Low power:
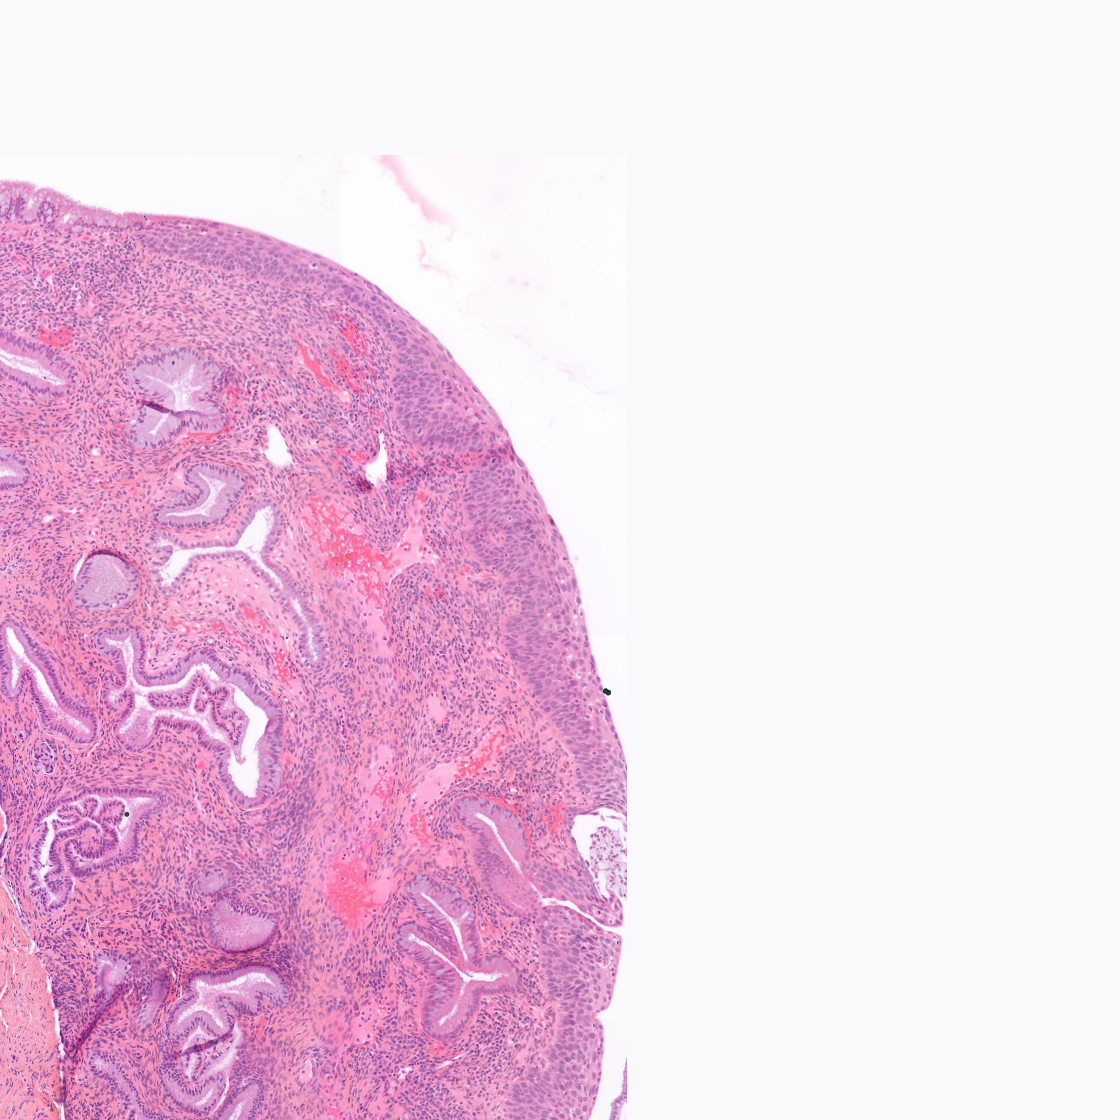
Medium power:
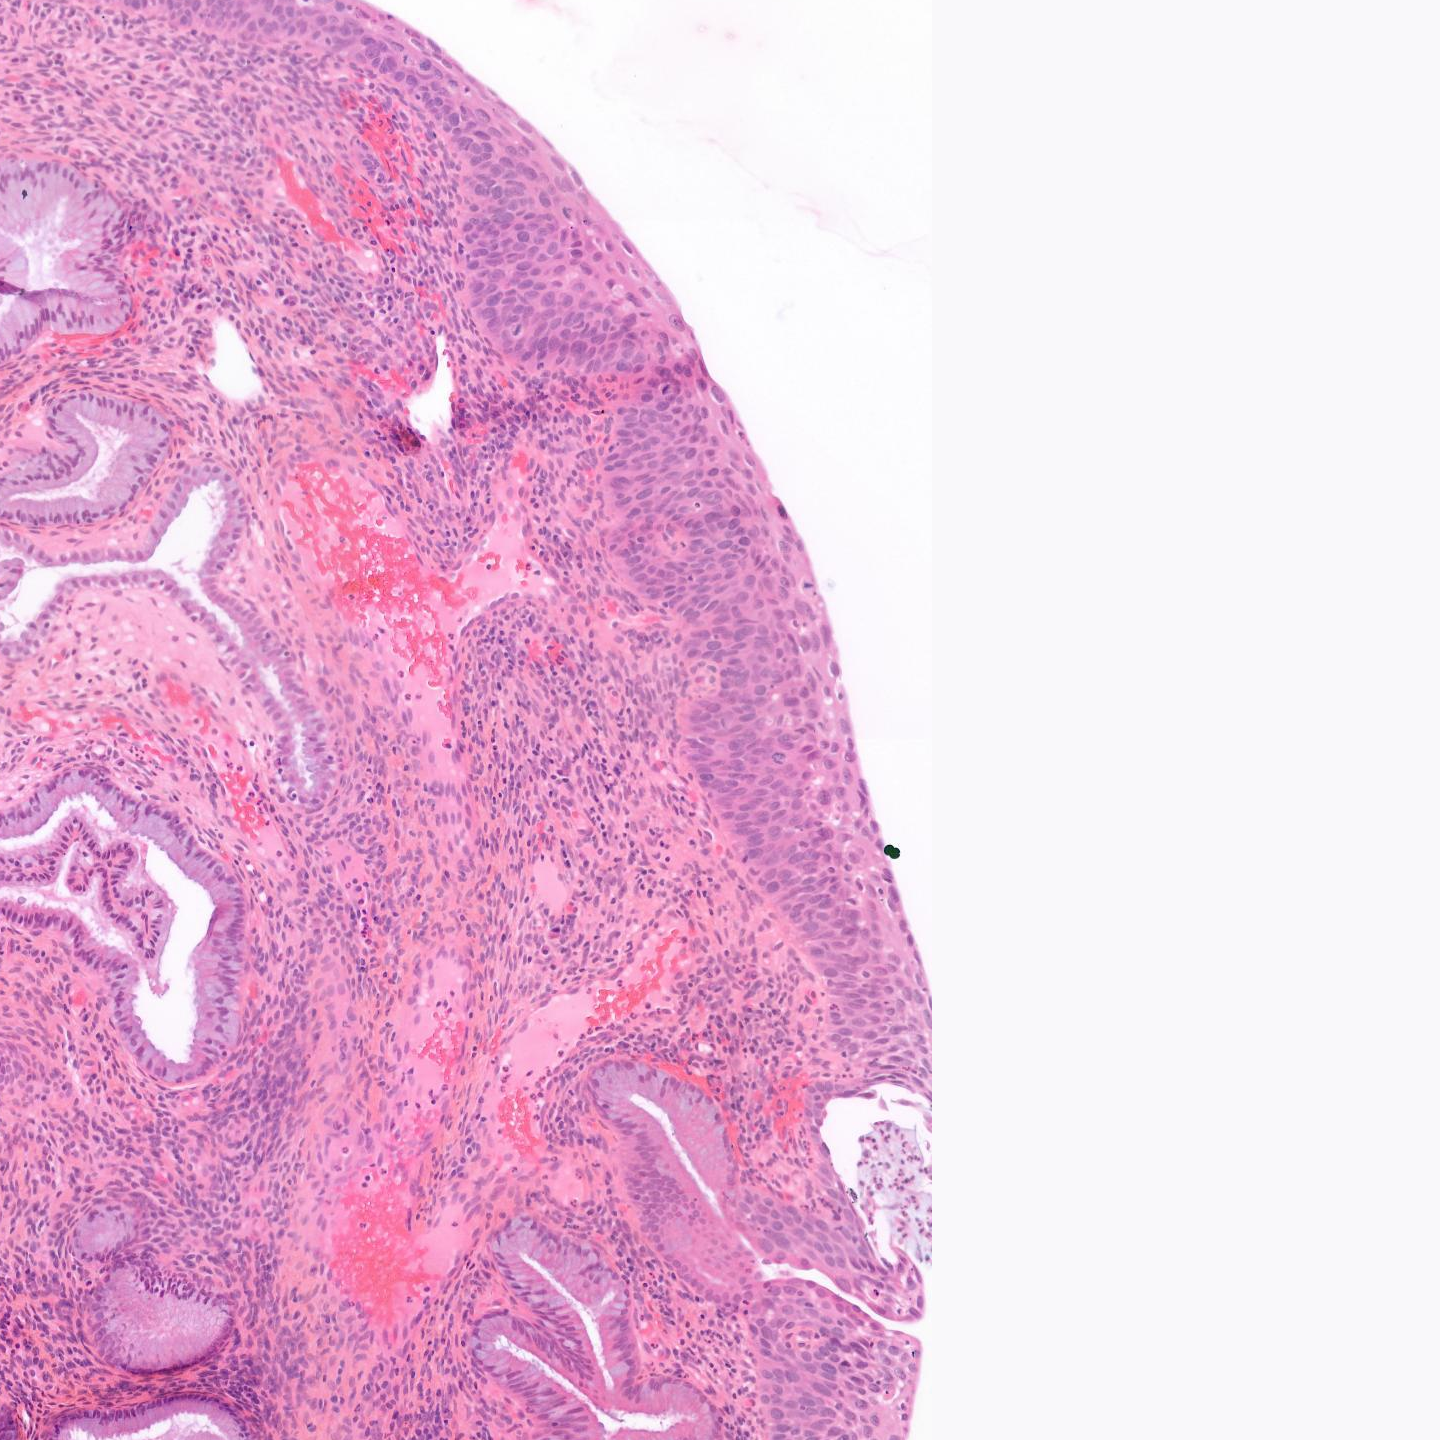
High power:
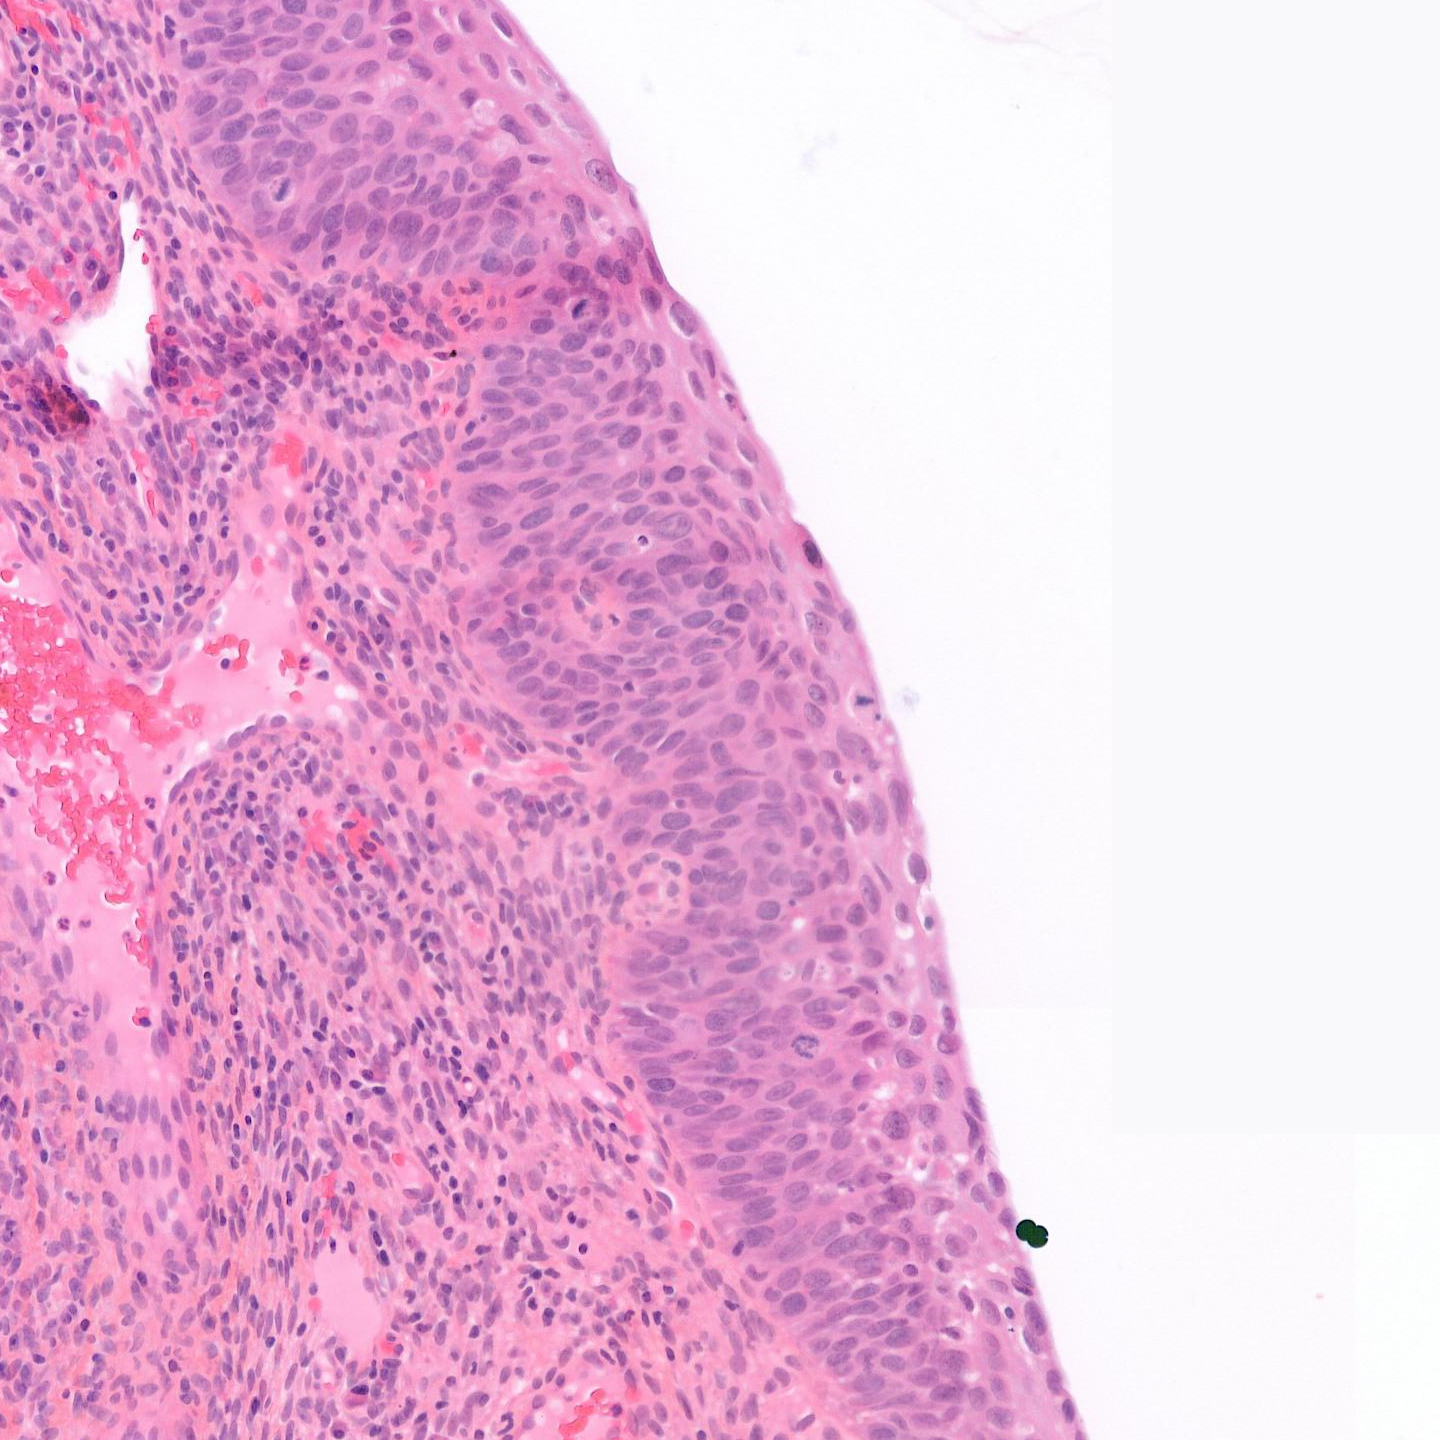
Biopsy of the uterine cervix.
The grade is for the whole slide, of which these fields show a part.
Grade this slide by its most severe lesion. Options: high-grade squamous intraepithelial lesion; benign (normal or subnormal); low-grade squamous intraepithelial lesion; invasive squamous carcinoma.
High-grade squamous intraepithelial lesion.